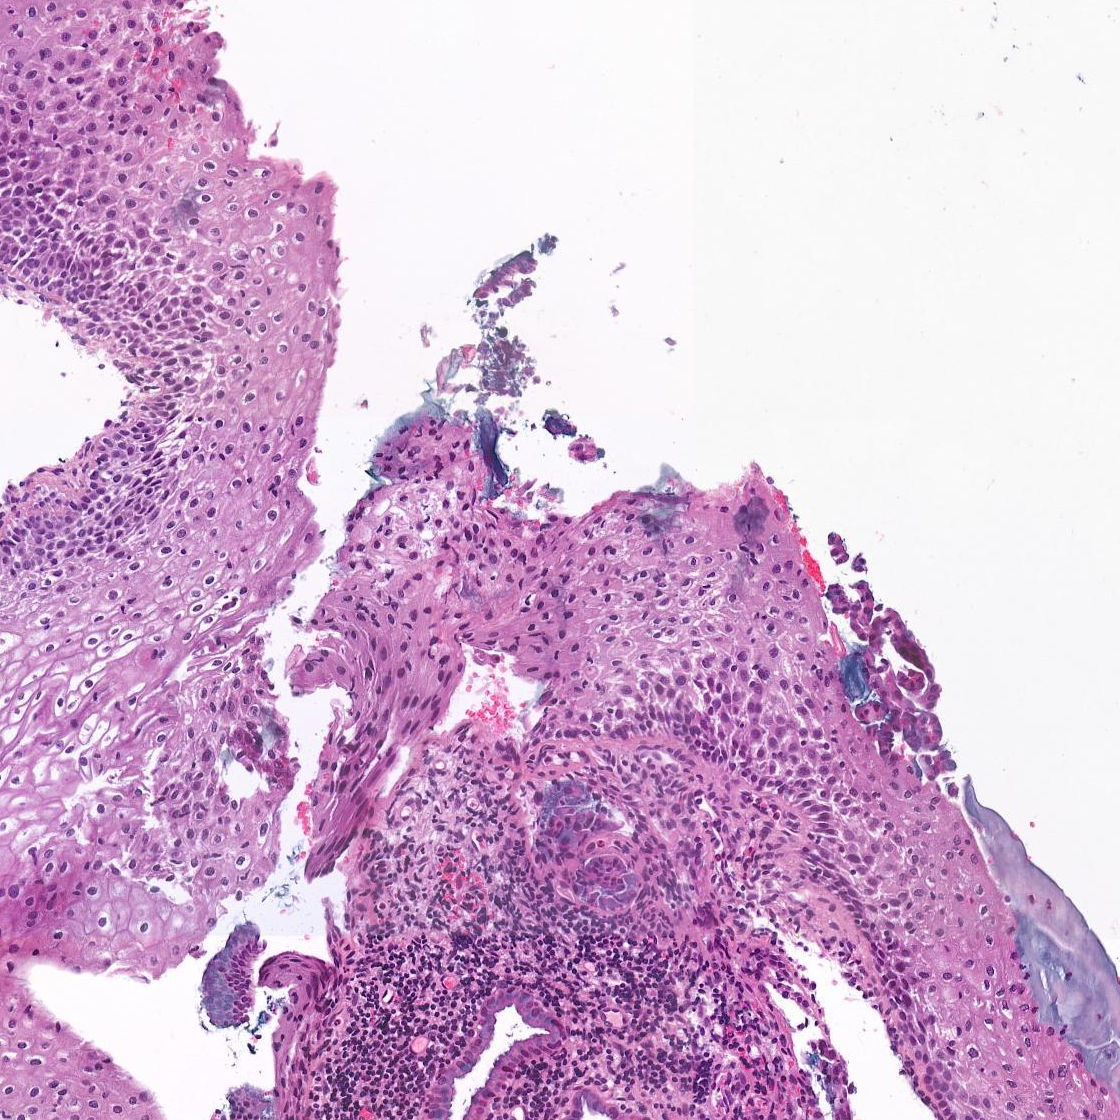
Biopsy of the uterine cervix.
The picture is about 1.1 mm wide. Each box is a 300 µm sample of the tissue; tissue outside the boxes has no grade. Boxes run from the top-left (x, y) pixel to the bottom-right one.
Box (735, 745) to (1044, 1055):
Benign.
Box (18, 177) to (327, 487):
Benign.